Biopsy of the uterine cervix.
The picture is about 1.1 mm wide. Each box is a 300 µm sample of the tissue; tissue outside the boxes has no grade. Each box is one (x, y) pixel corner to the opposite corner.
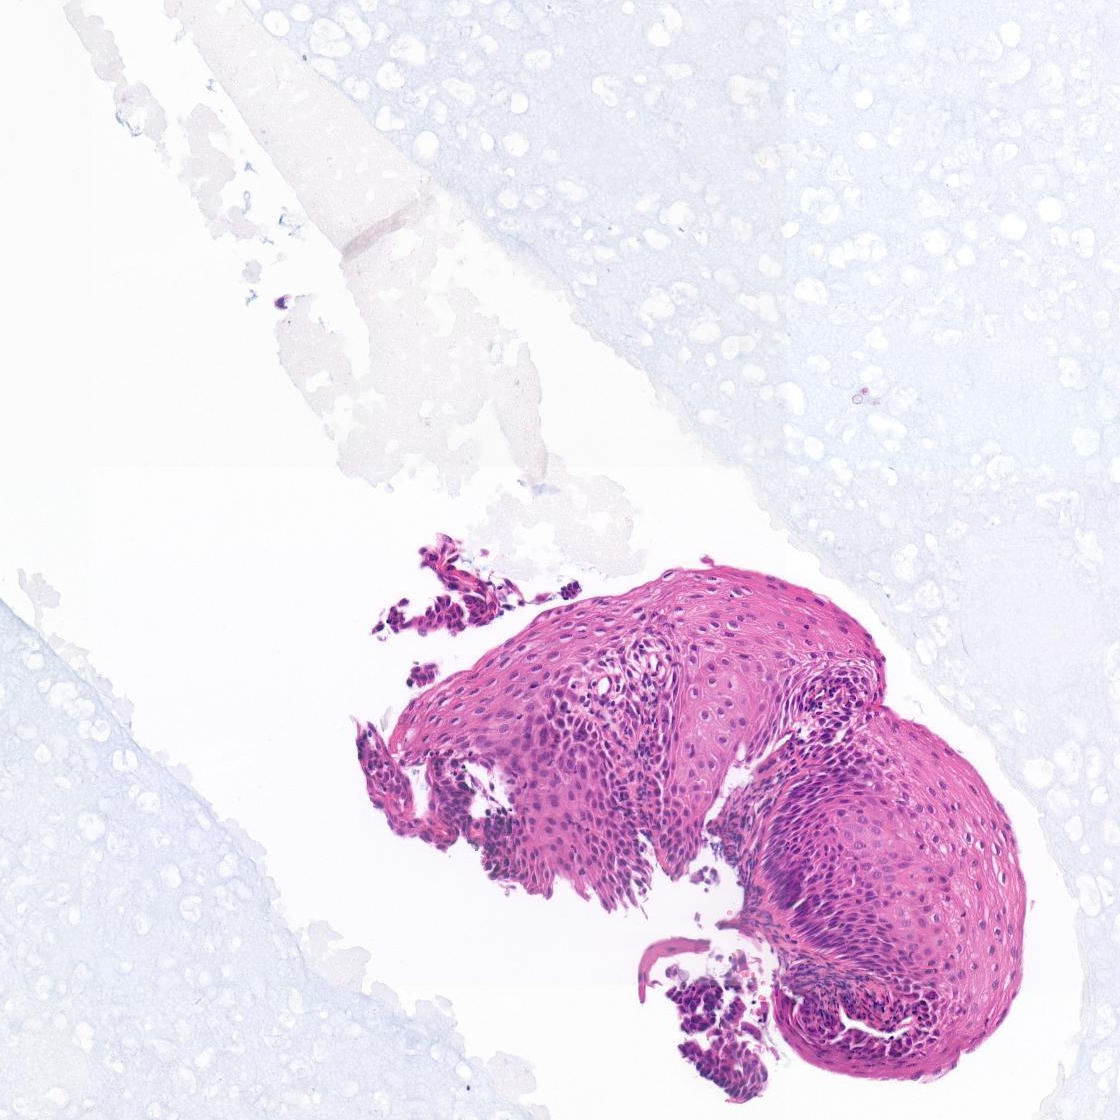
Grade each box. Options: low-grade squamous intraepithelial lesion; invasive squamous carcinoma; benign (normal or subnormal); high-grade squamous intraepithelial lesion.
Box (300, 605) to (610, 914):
Benign (normal or subnormal).
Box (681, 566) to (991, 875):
Benign (normal or subnormal).
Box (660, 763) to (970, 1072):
Benign (normal or subnormal).
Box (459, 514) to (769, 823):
Benign (normal or subnormal).